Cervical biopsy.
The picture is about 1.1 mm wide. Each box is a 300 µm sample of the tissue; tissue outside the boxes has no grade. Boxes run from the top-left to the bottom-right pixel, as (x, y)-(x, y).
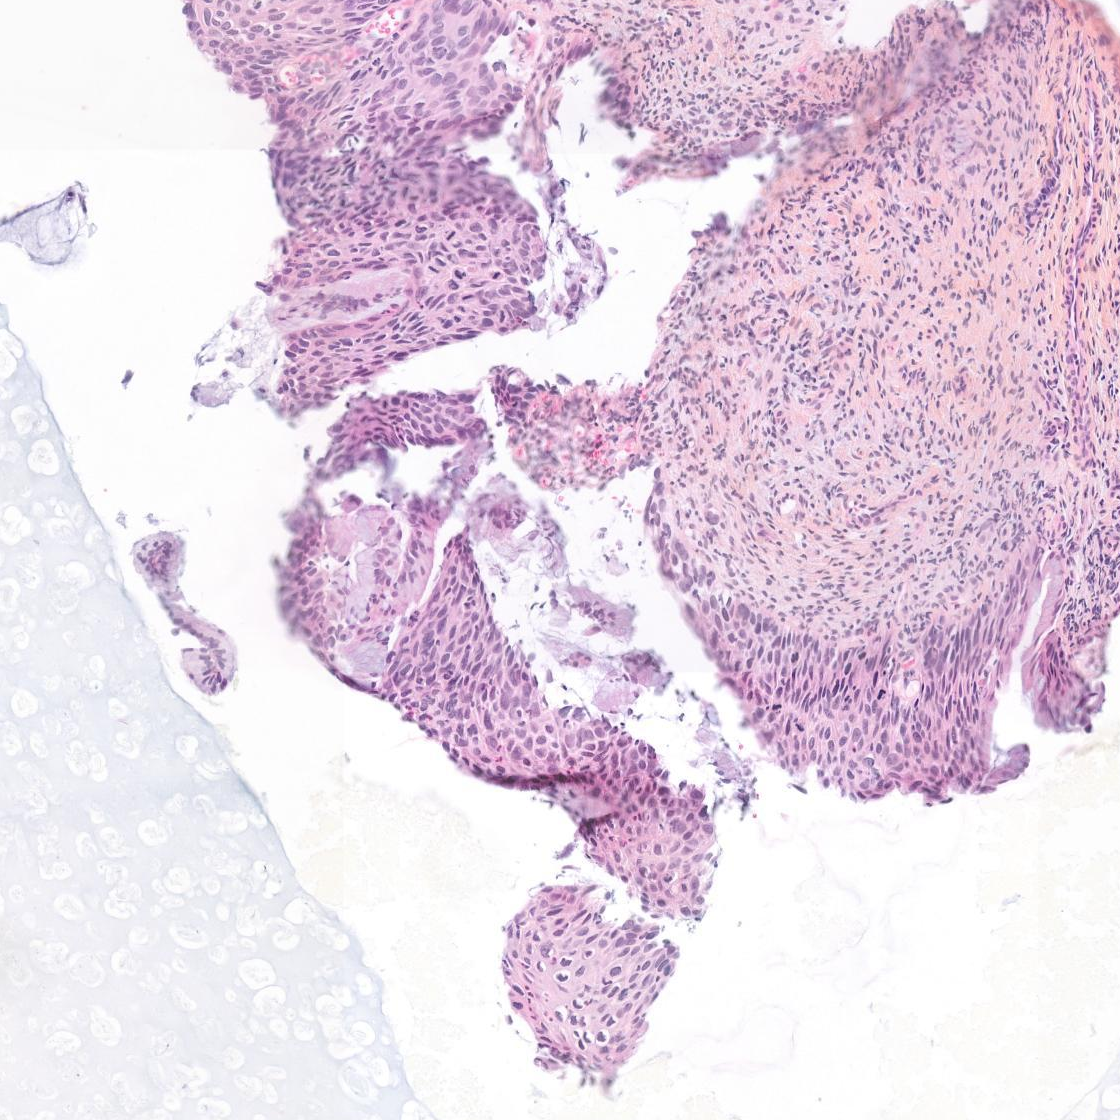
HSIL (high-grade squamous intraepithelial lesion): (347, 20)-(657, 329); (663, 464)-(973, 773)